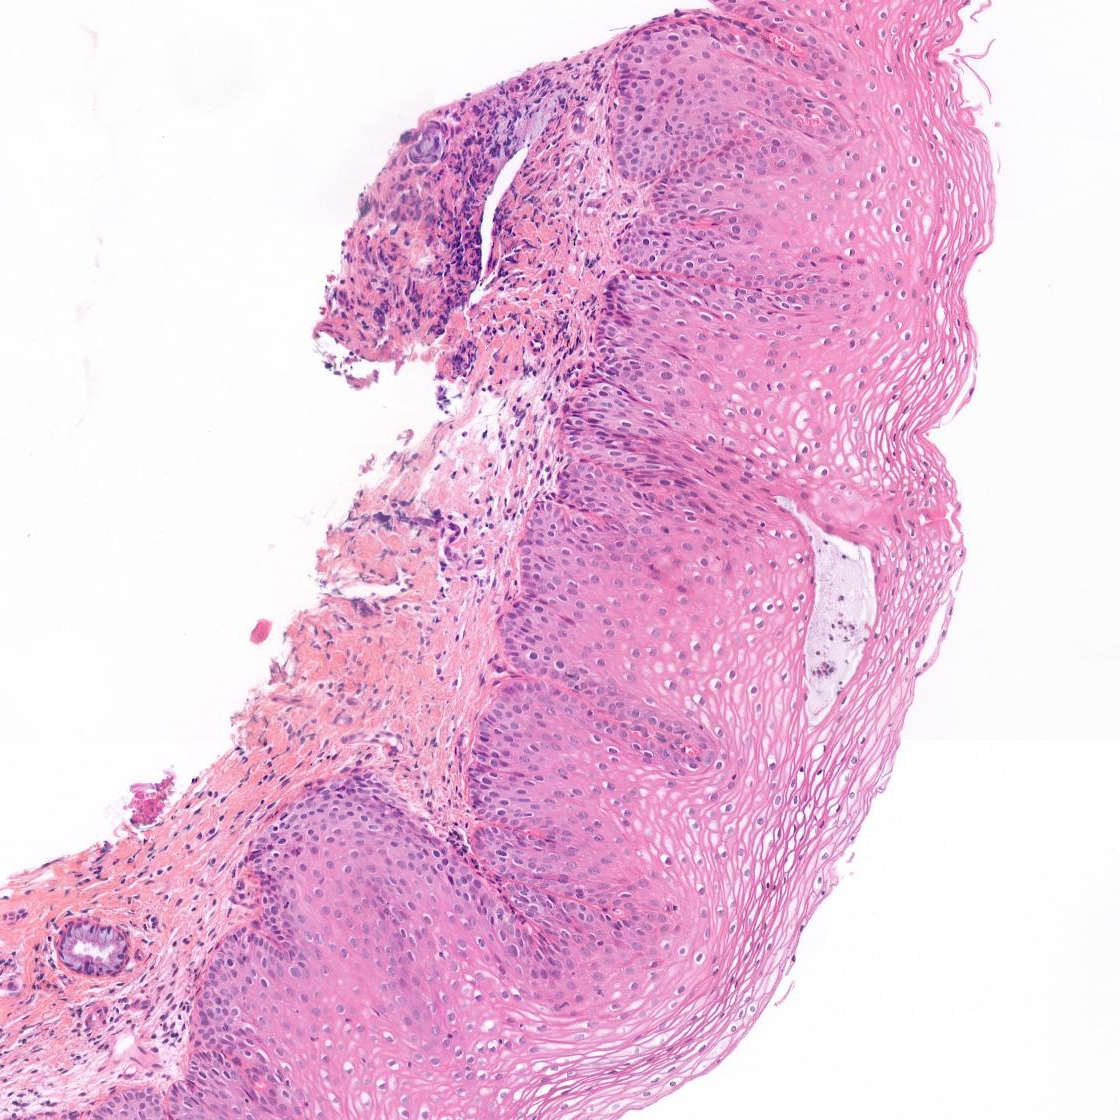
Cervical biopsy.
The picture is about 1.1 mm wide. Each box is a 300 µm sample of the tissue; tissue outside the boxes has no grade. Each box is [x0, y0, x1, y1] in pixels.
Benign (normal or subnormal): [506, 73, 816, 382]; [202, 689, 512, 998]